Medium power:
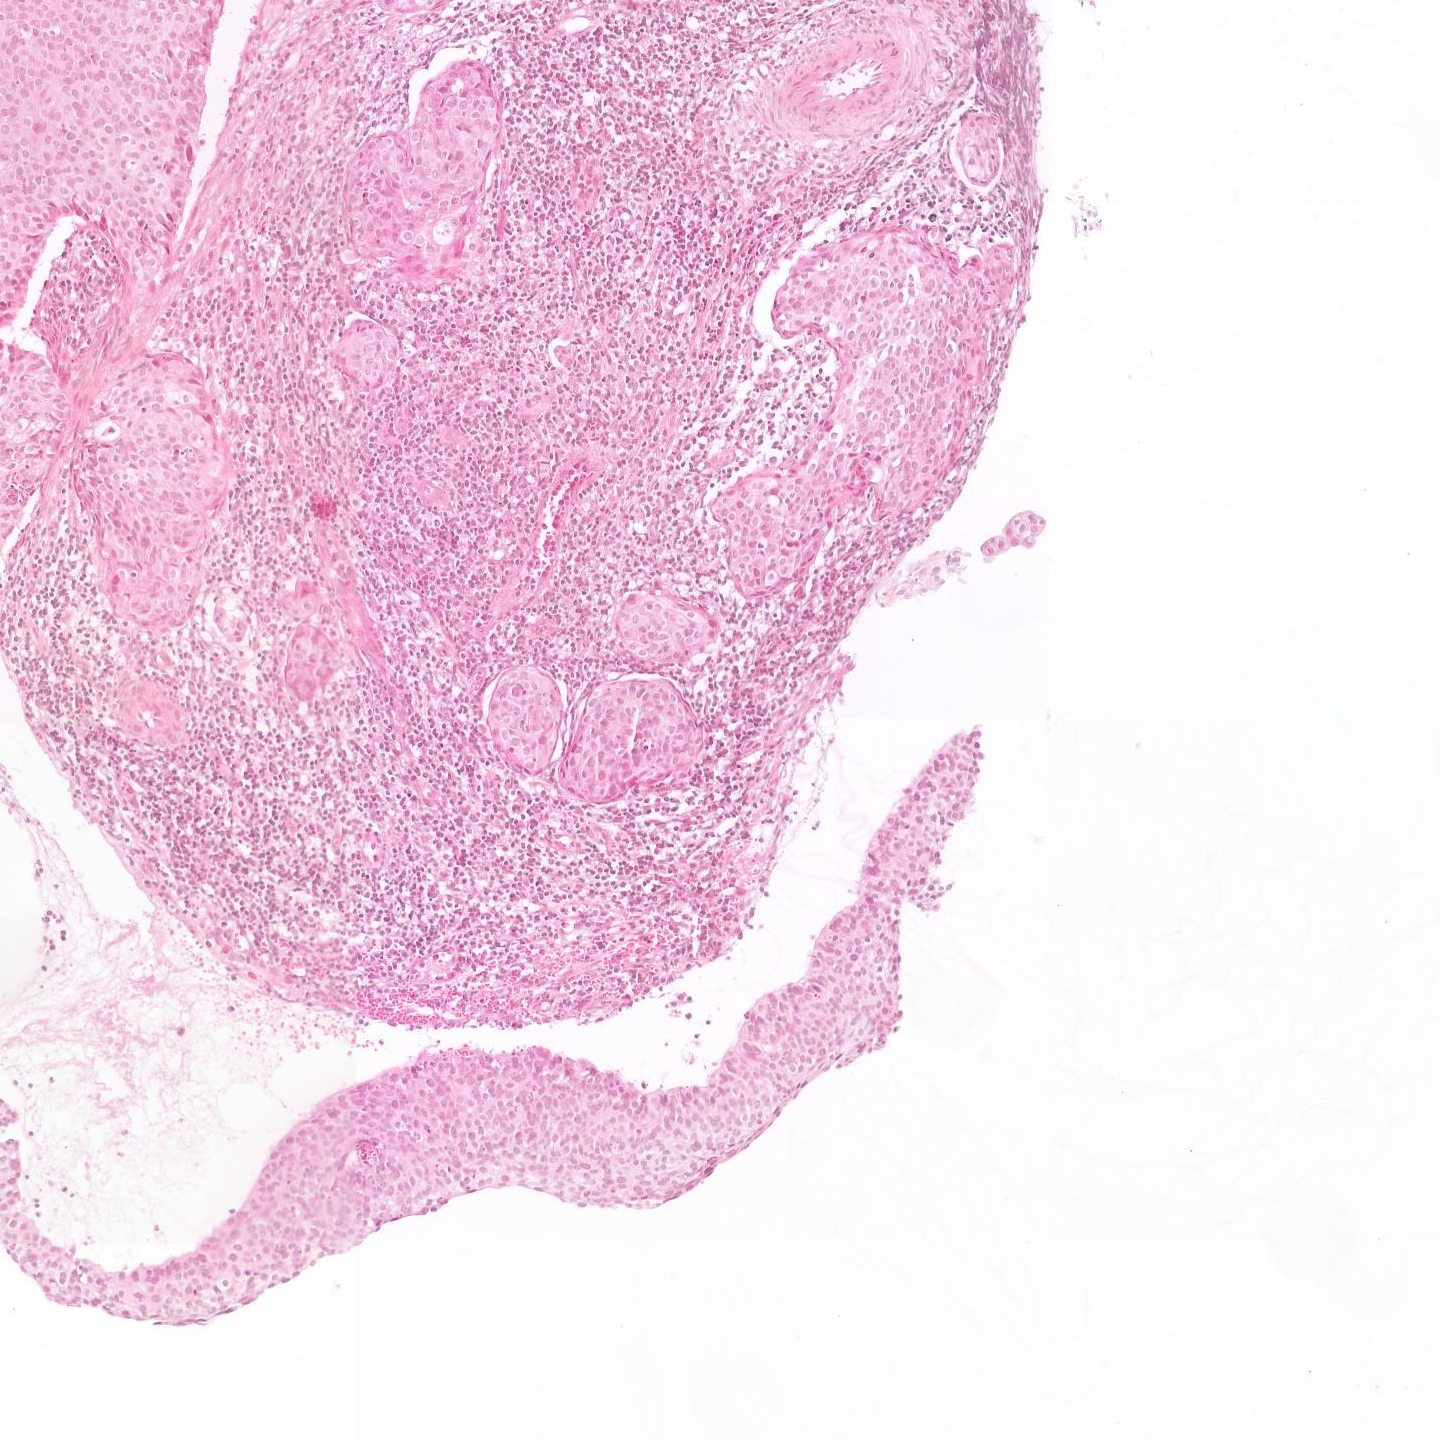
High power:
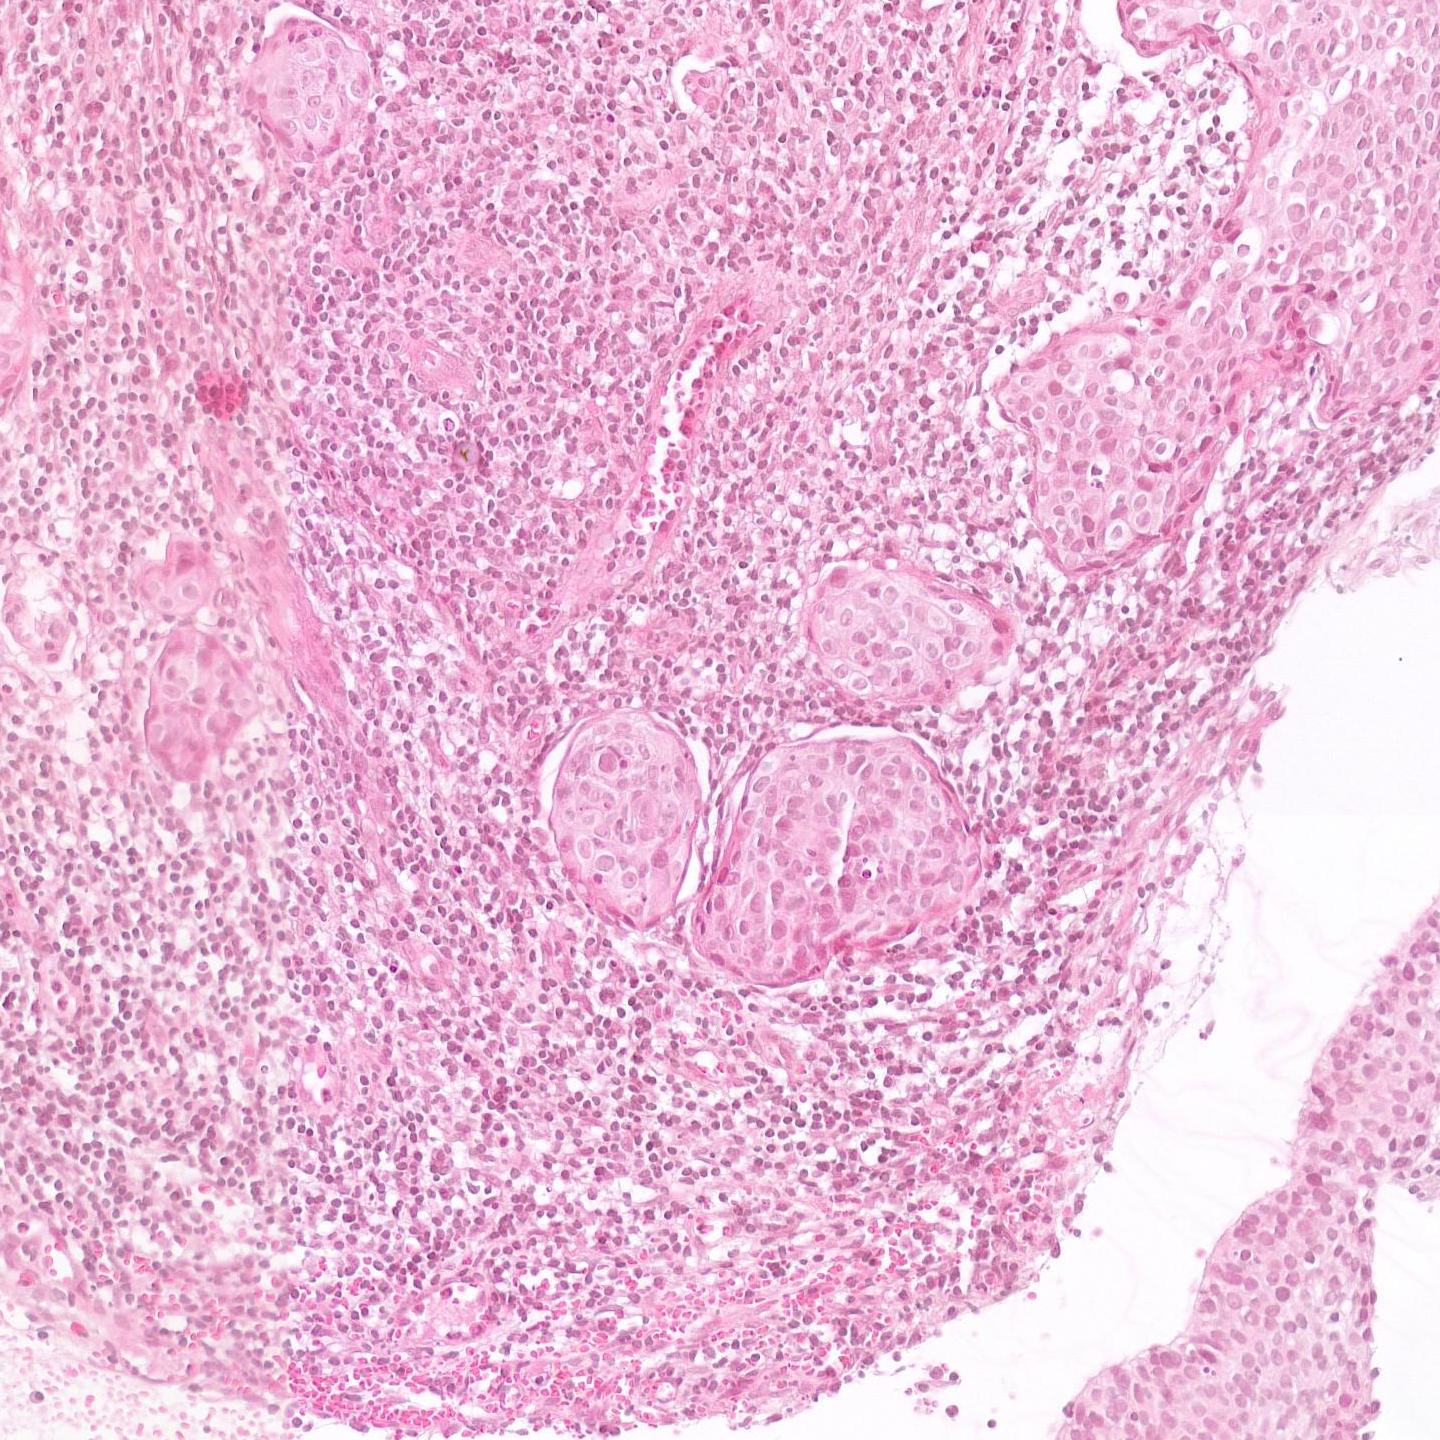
Cervical biopsy.
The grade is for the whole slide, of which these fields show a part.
Invasive cancer (squamous carcinoma).